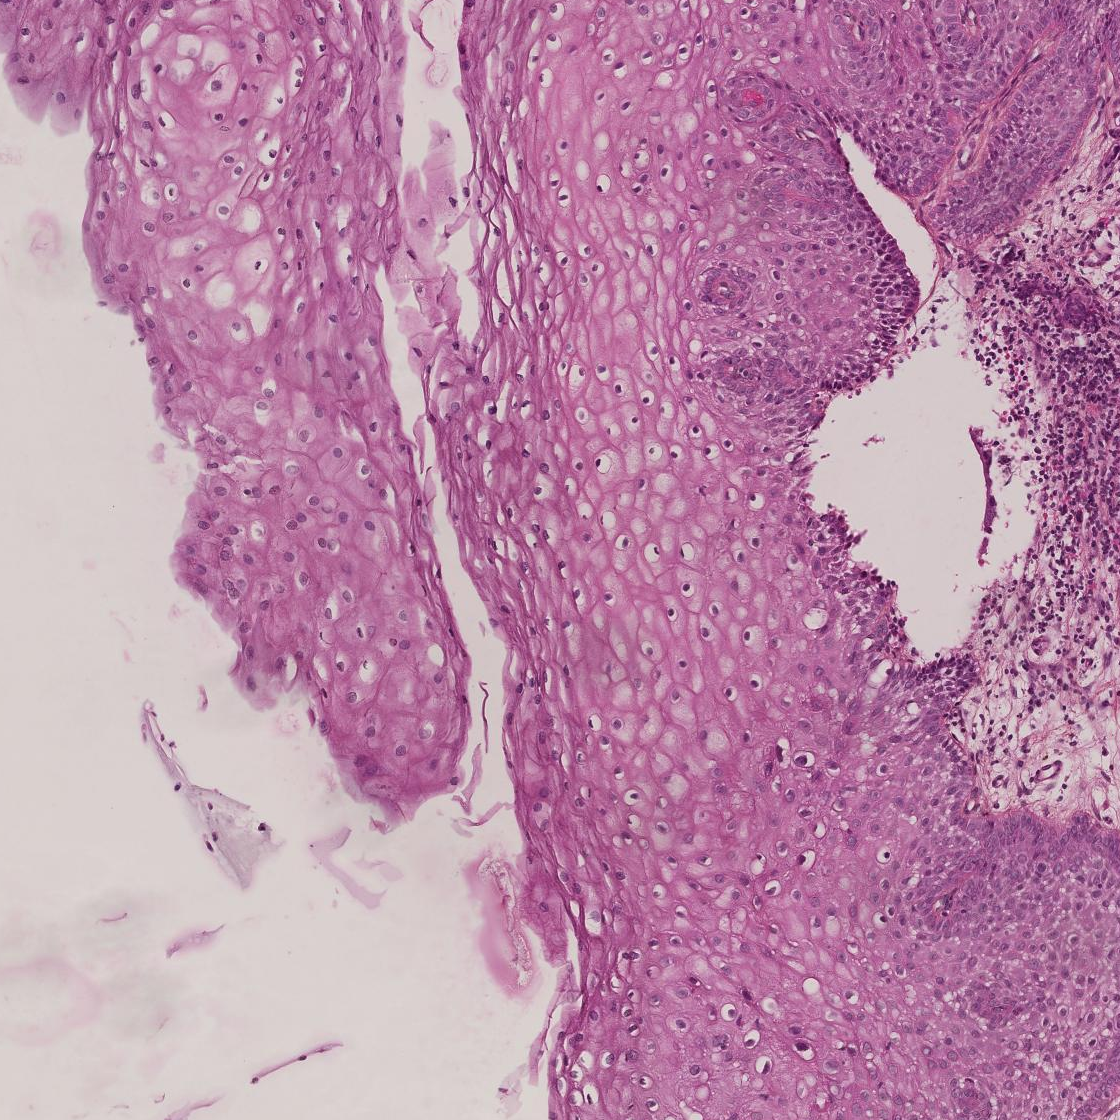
Biopsy of the uterine cervix.
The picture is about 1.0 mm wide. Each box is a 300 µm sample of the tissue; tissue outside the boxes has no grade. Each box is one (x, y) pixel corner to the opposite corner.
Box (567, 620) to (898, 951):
Benign.